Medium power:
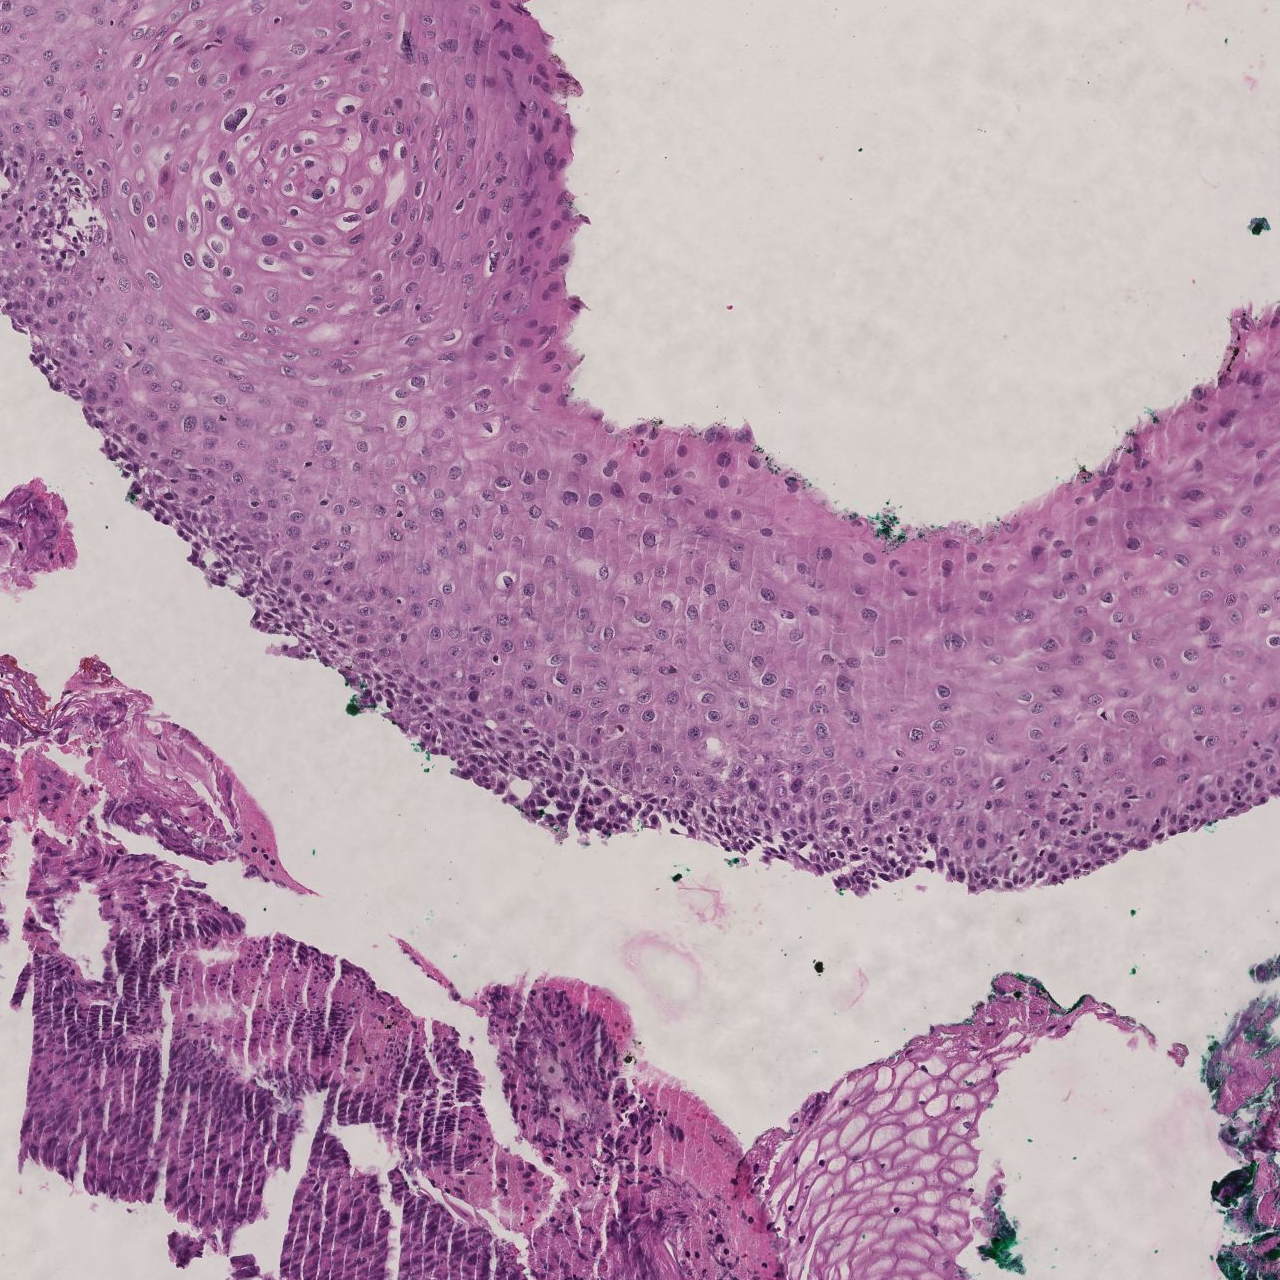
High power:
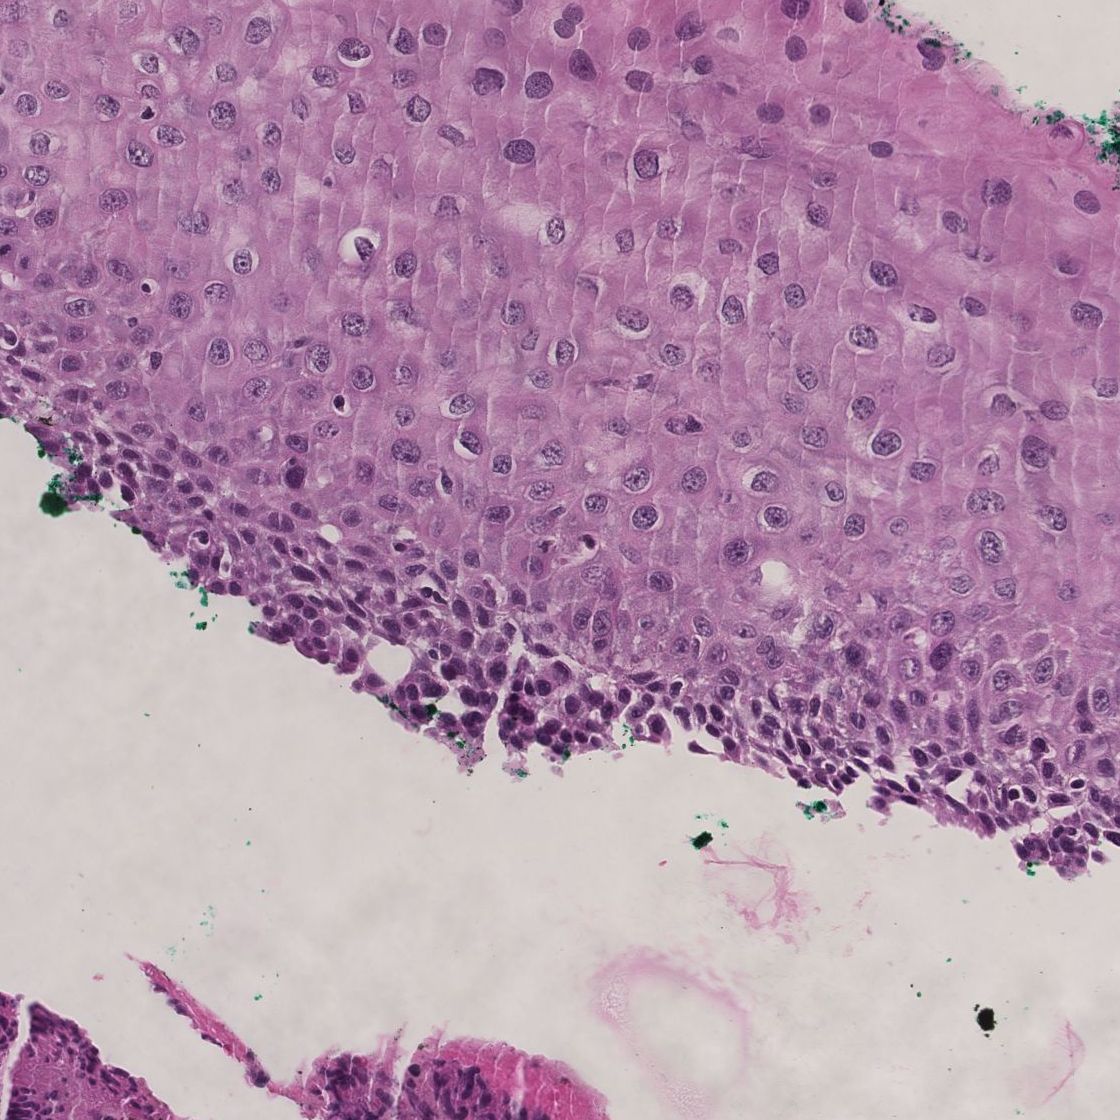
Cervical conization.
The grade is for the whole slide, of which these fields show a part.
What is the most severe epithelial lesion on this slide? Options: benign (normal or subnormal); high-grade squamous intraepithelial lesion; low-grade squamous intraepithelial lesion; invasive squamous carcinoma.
Low-grade squamous intraepithelial lesion.